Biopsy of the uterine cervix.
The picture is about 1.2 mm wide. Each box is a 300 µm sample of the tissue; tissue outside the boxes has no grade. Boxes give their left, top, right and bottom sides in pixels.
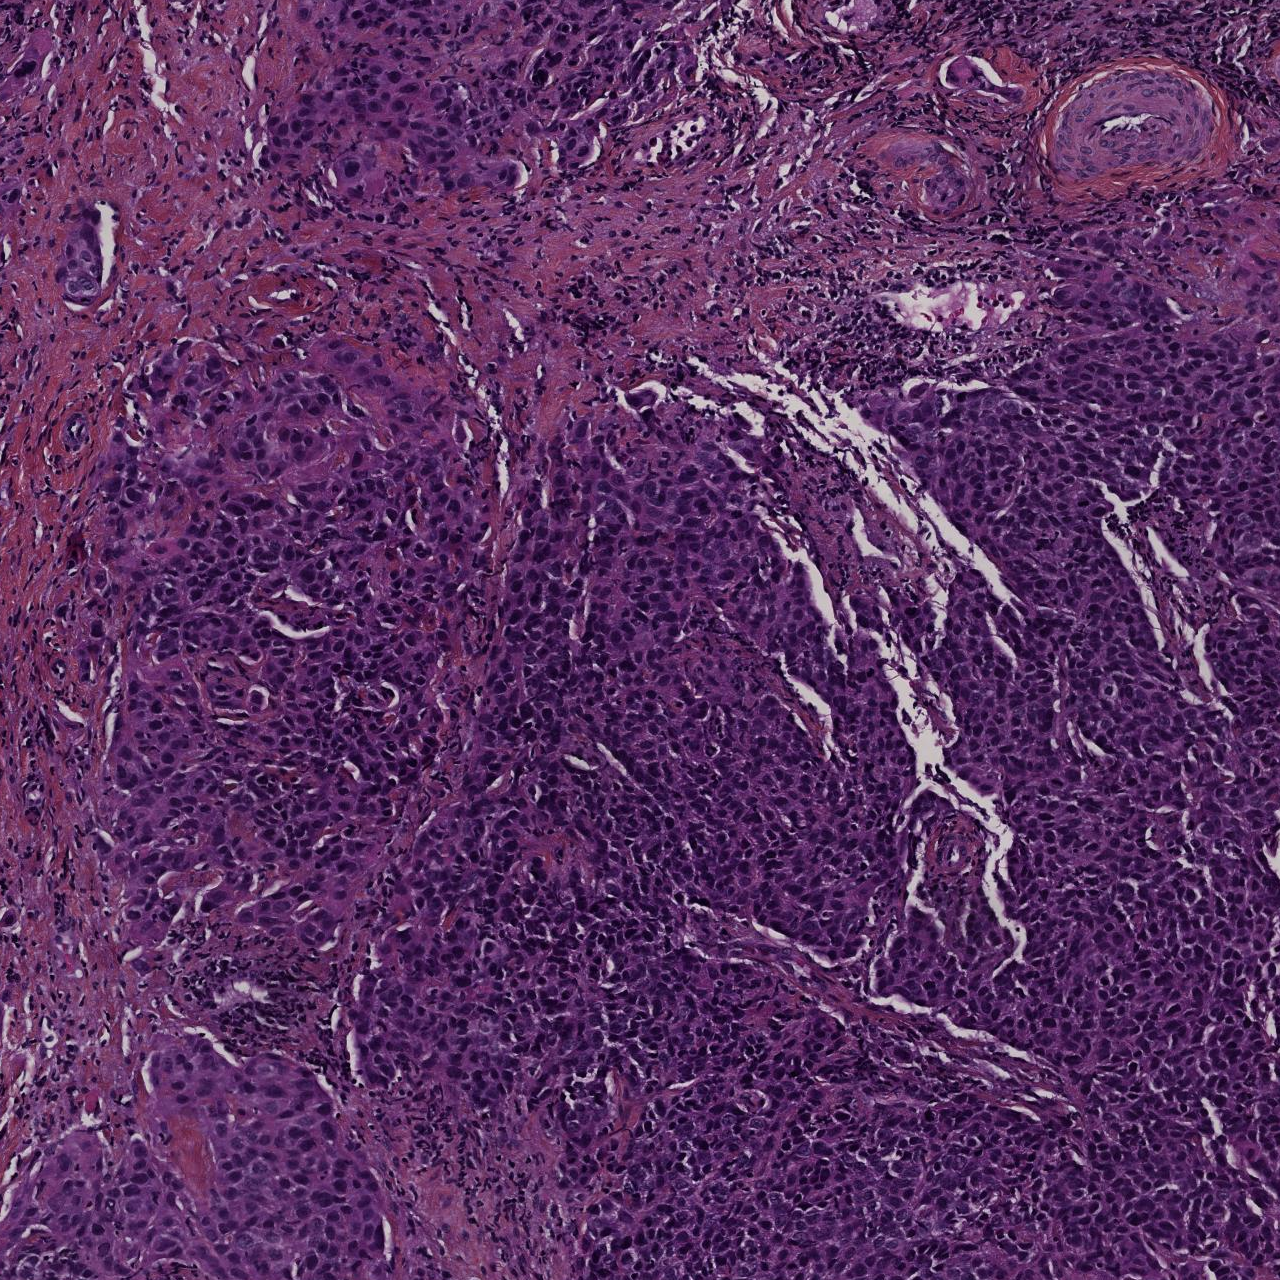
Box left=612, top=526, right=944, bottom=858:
Invasive squamous carcinoma.